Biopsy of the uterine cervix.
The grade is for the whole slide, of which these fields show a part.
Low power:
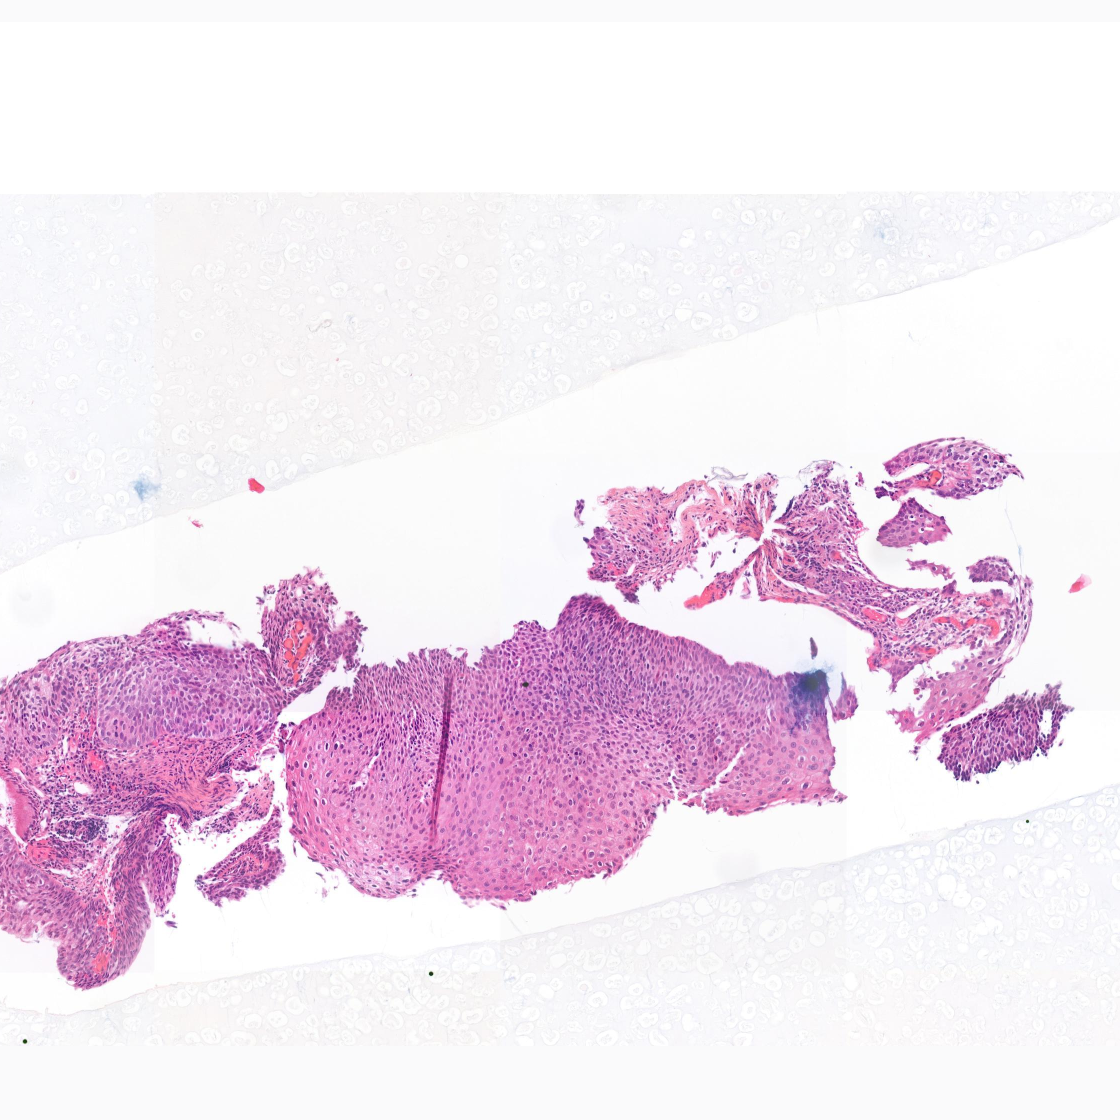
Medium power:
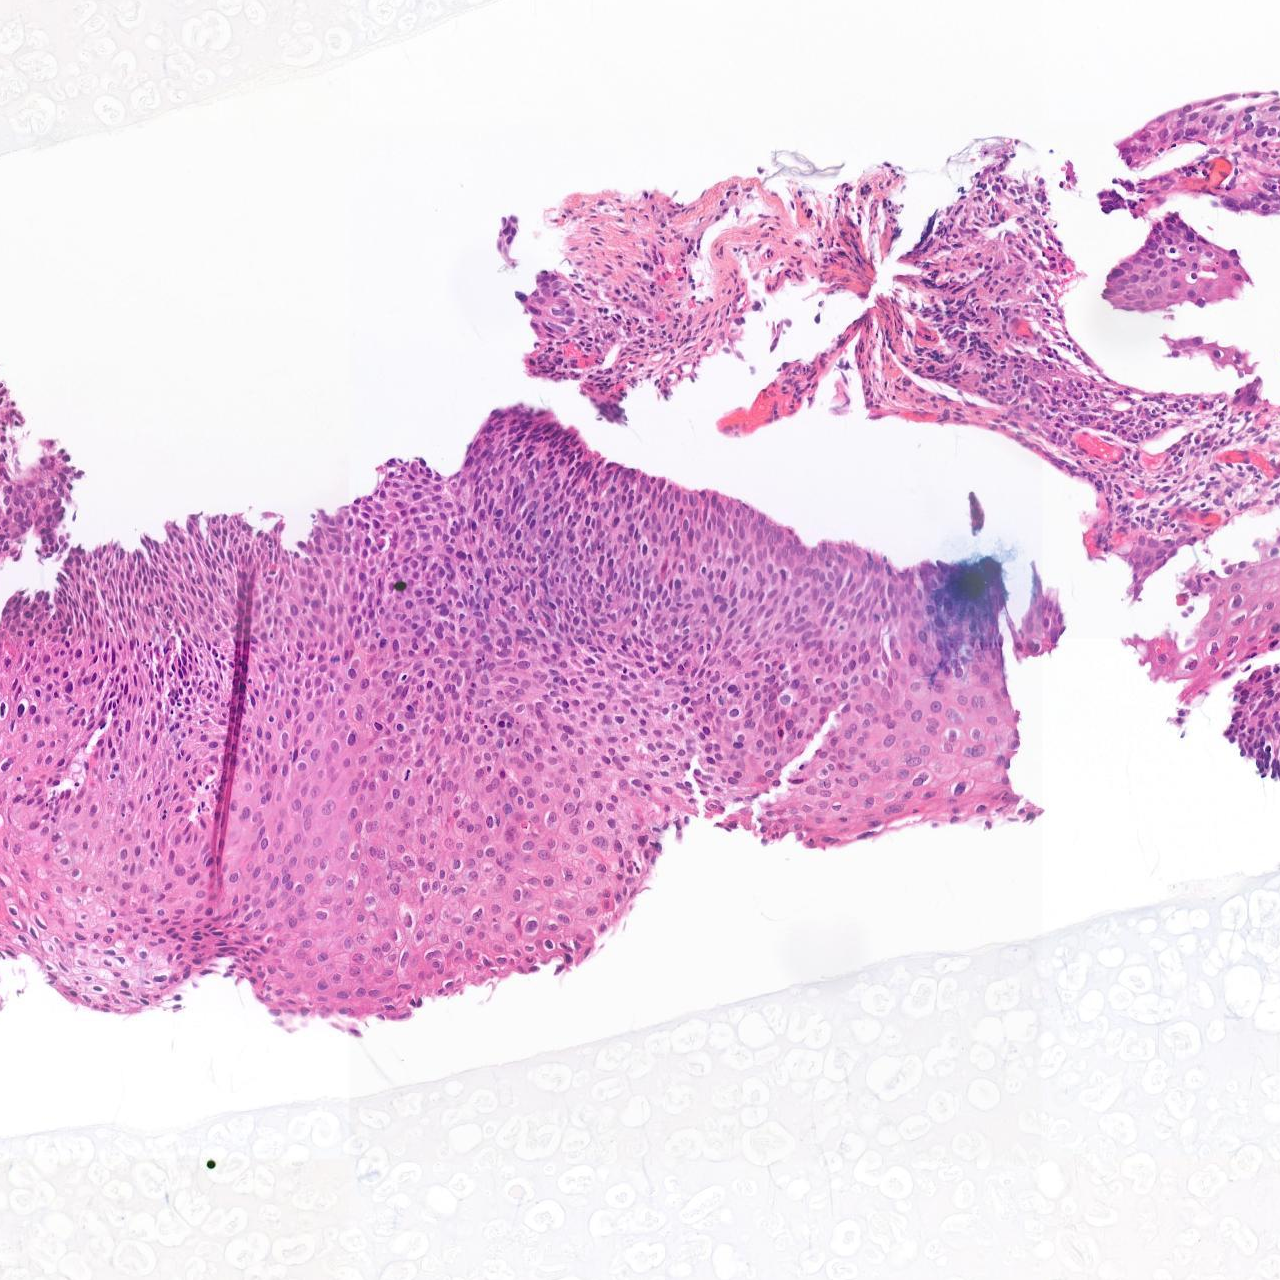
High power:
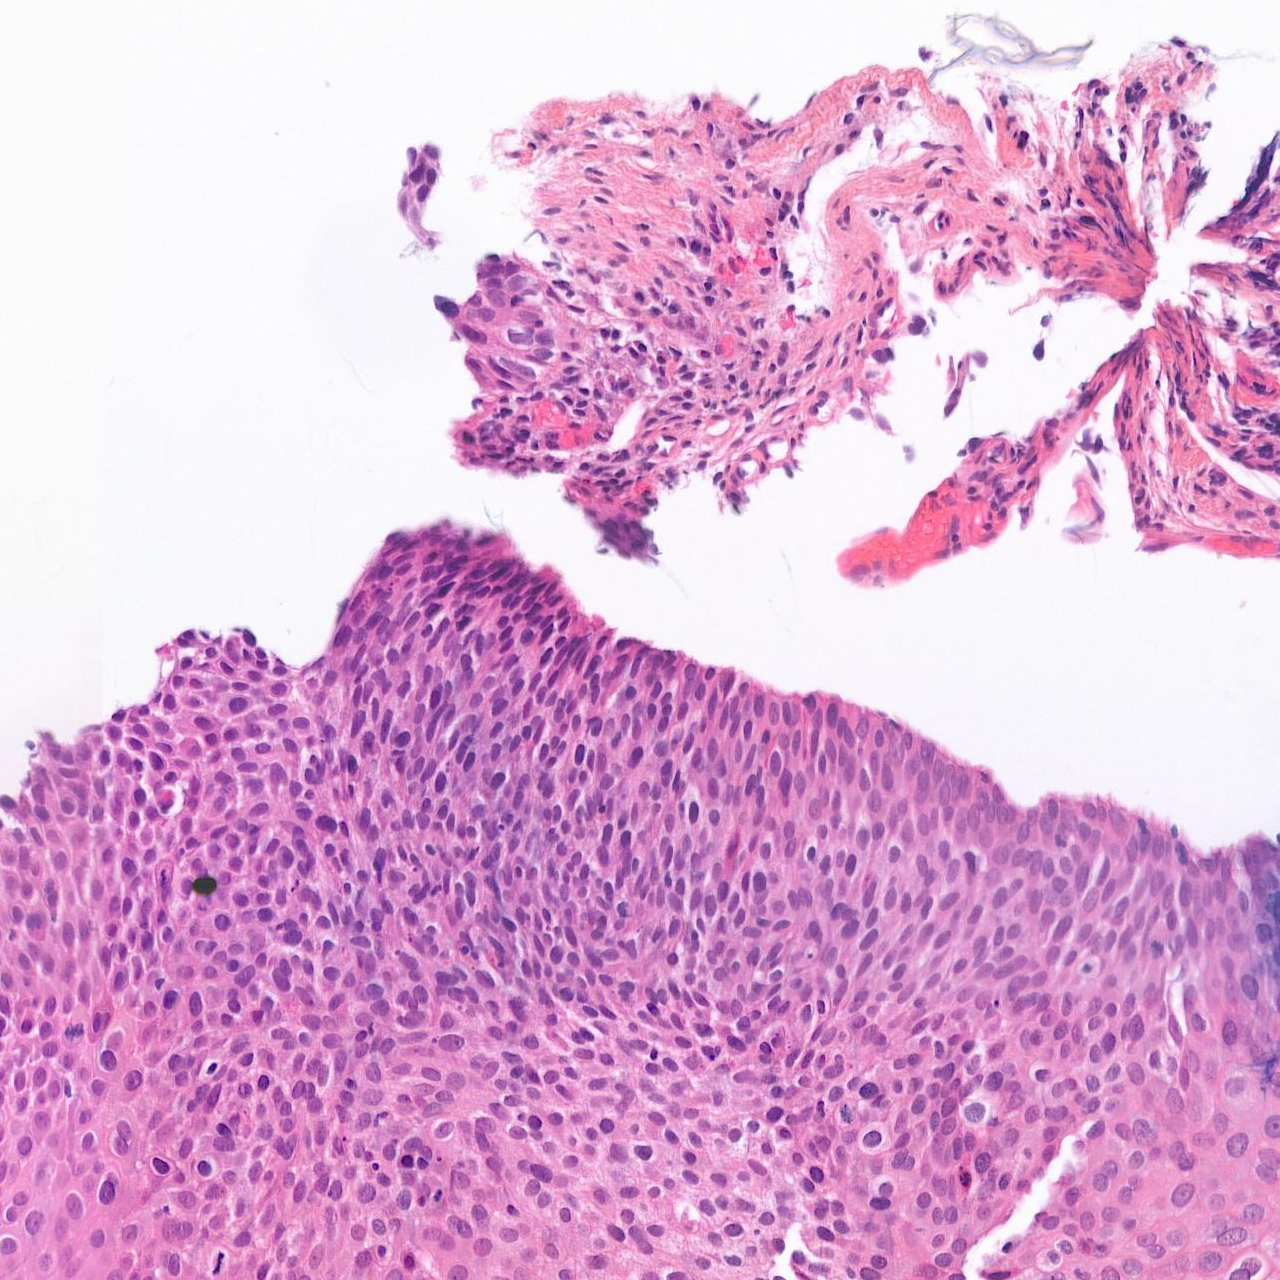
Most severe finding on the slide: high-grade squamous intraepithelial lesion.